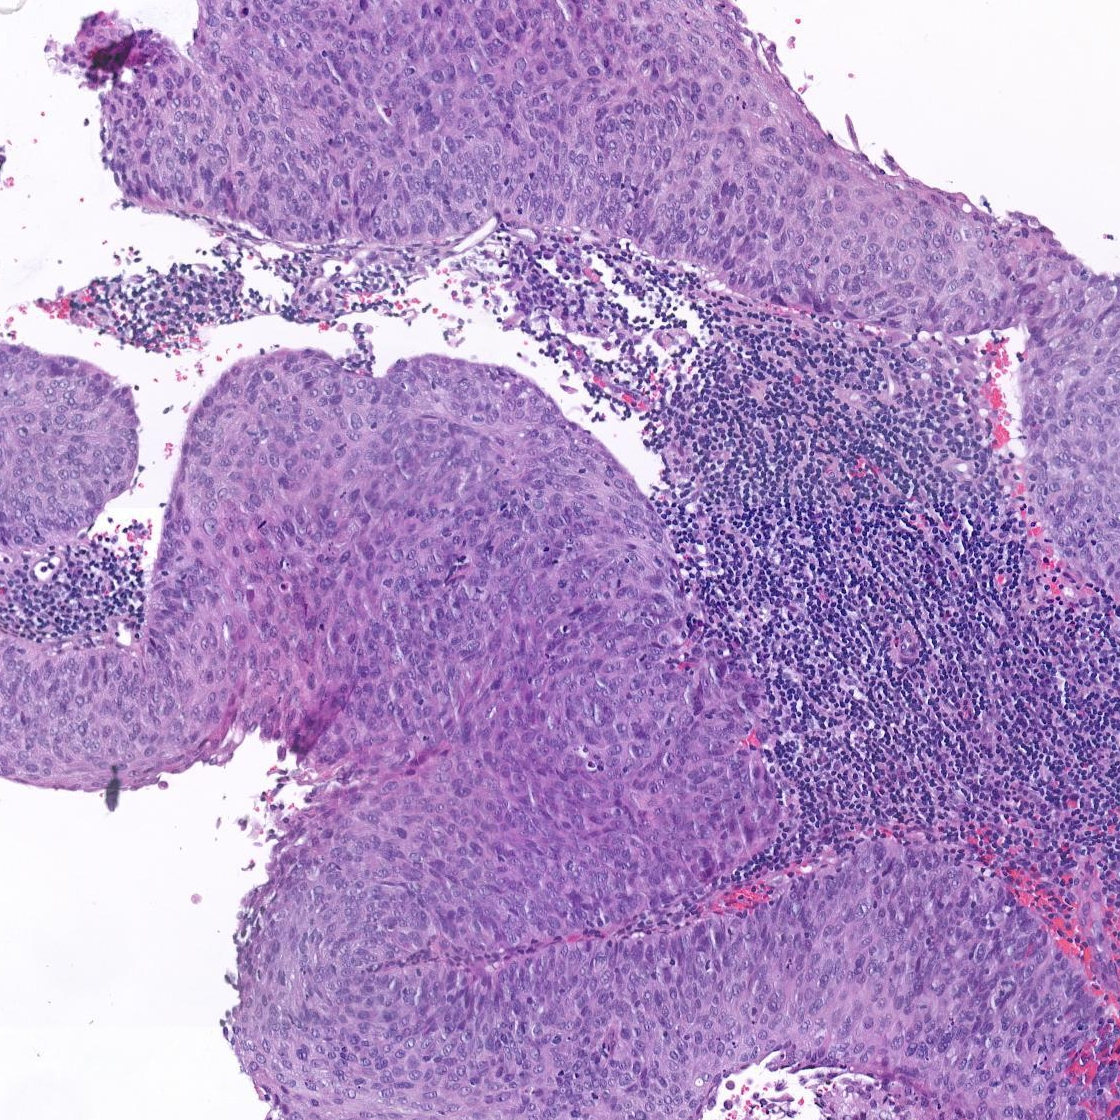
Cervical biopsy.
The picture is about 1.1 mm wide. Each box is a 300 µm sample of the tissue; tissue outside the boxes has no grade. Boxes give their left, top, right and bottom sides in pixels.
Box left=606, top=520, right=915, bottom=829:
Invasive cancer (squamous carcinoma).